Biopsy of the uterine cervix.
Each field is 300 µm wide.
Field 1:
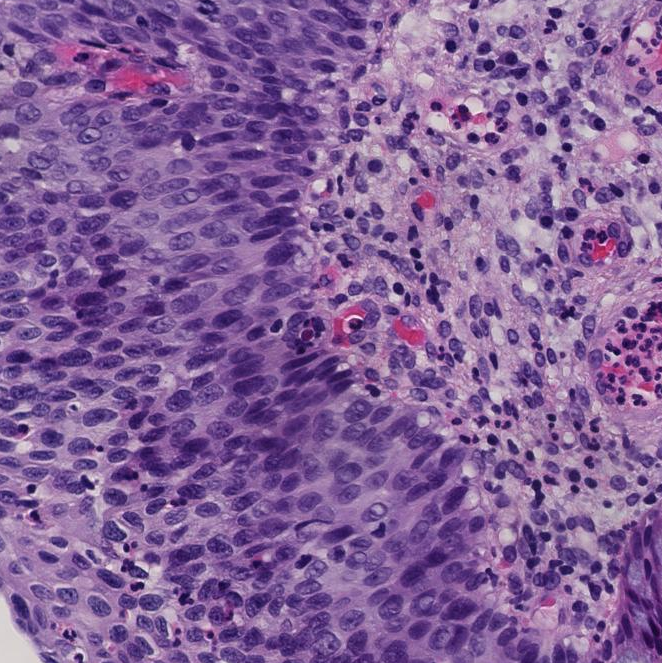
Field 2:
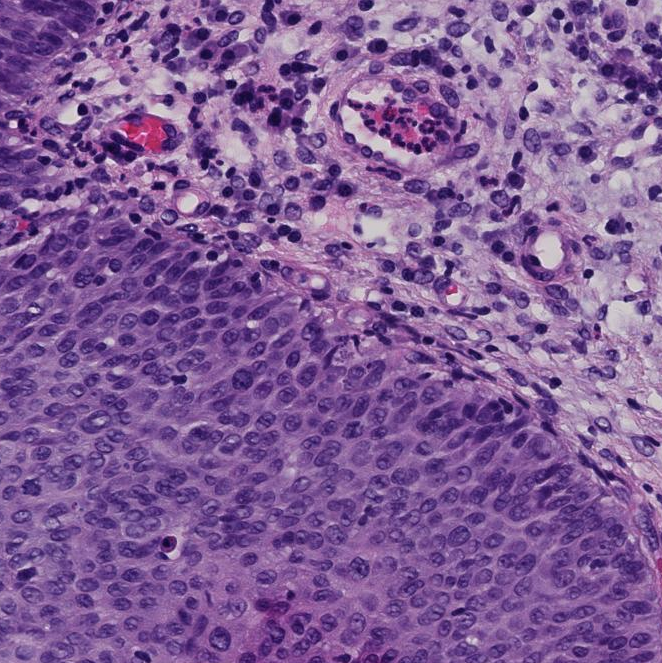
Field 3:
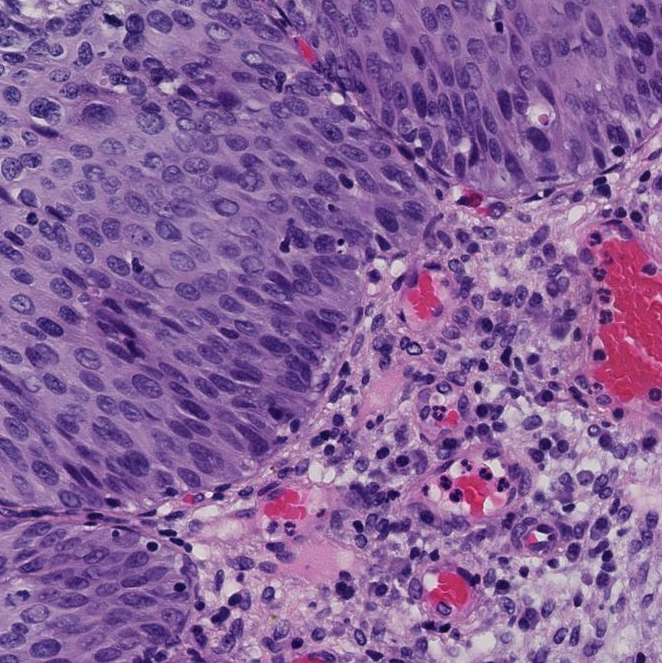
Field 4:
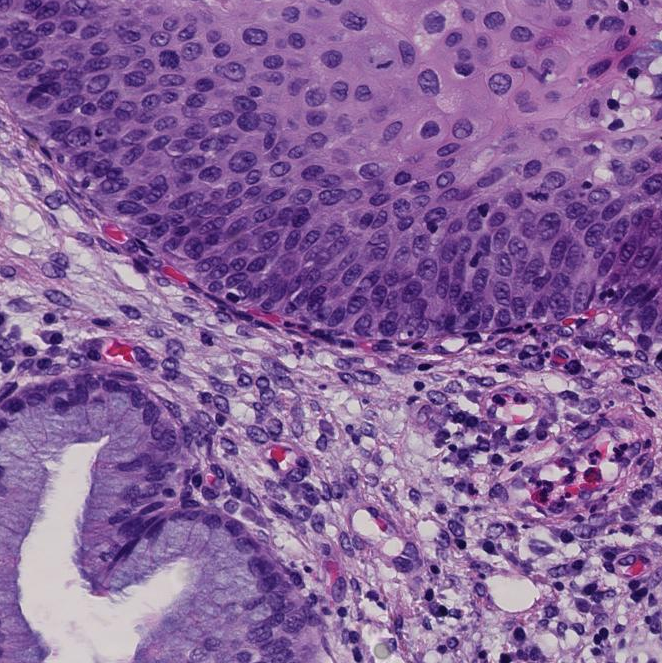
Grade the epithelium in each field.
Field 1: HSIL (high-grade squamous intraepithelial lesion).
Field 2: HSIL (high-grade squamous intraepithelial lesion).
Field 3: HSIL (high-grade squamous intraepithelial lesion).
Field 4: HSIL (high-grade squamous intraepithelial lesion).